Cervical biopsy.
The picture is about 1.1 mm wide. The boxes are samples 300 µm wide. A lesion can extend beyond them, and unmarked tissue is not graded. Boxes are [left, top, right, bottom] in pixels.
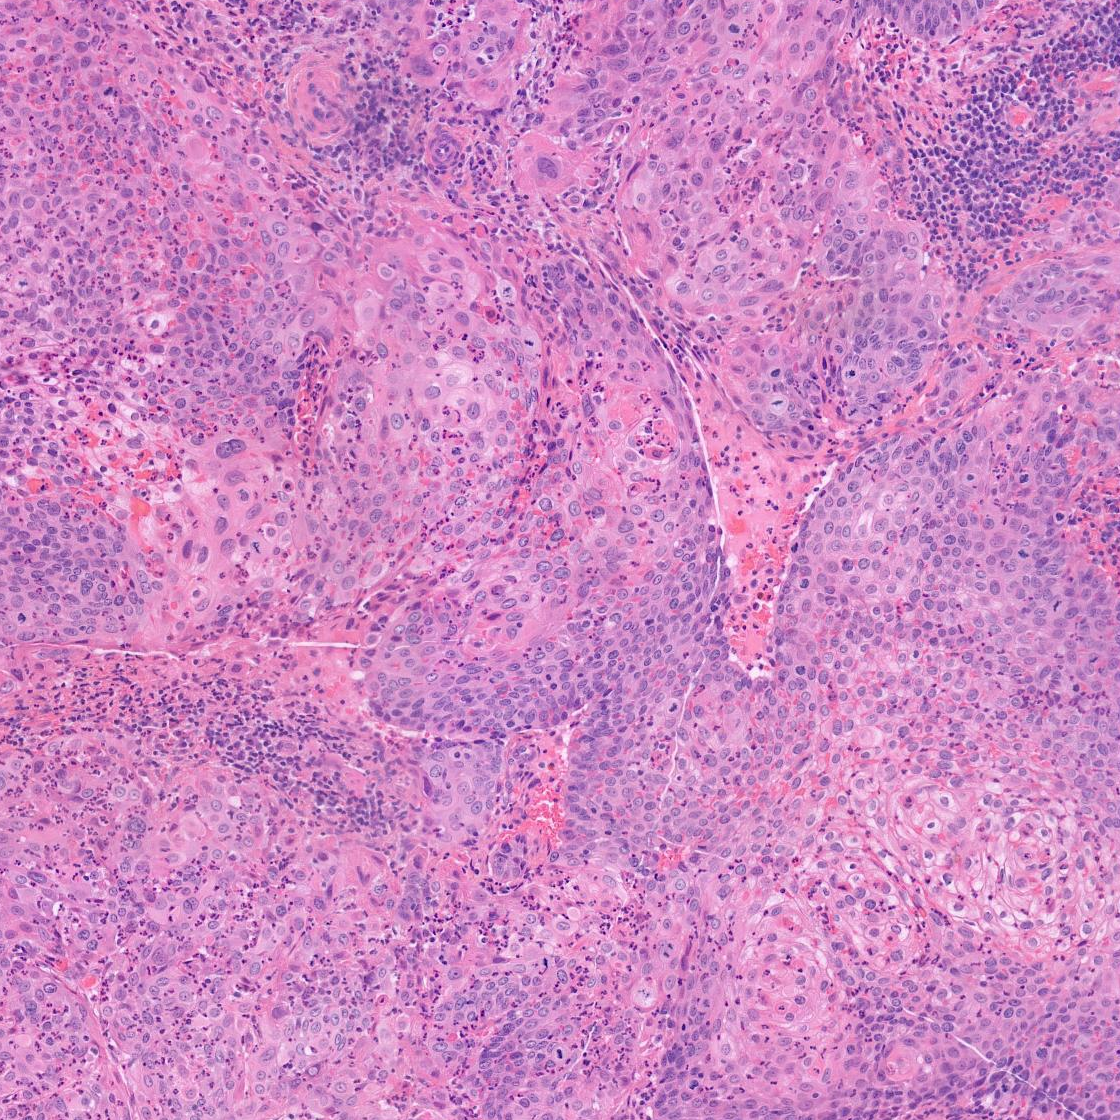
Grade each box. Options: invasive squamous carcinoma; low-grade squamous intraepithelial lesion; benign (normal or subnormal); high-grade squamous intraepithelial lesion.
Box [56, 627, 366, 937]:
Invasive squamous carcinoma.
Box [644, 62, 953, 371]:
Invasive squamous carcinoma.